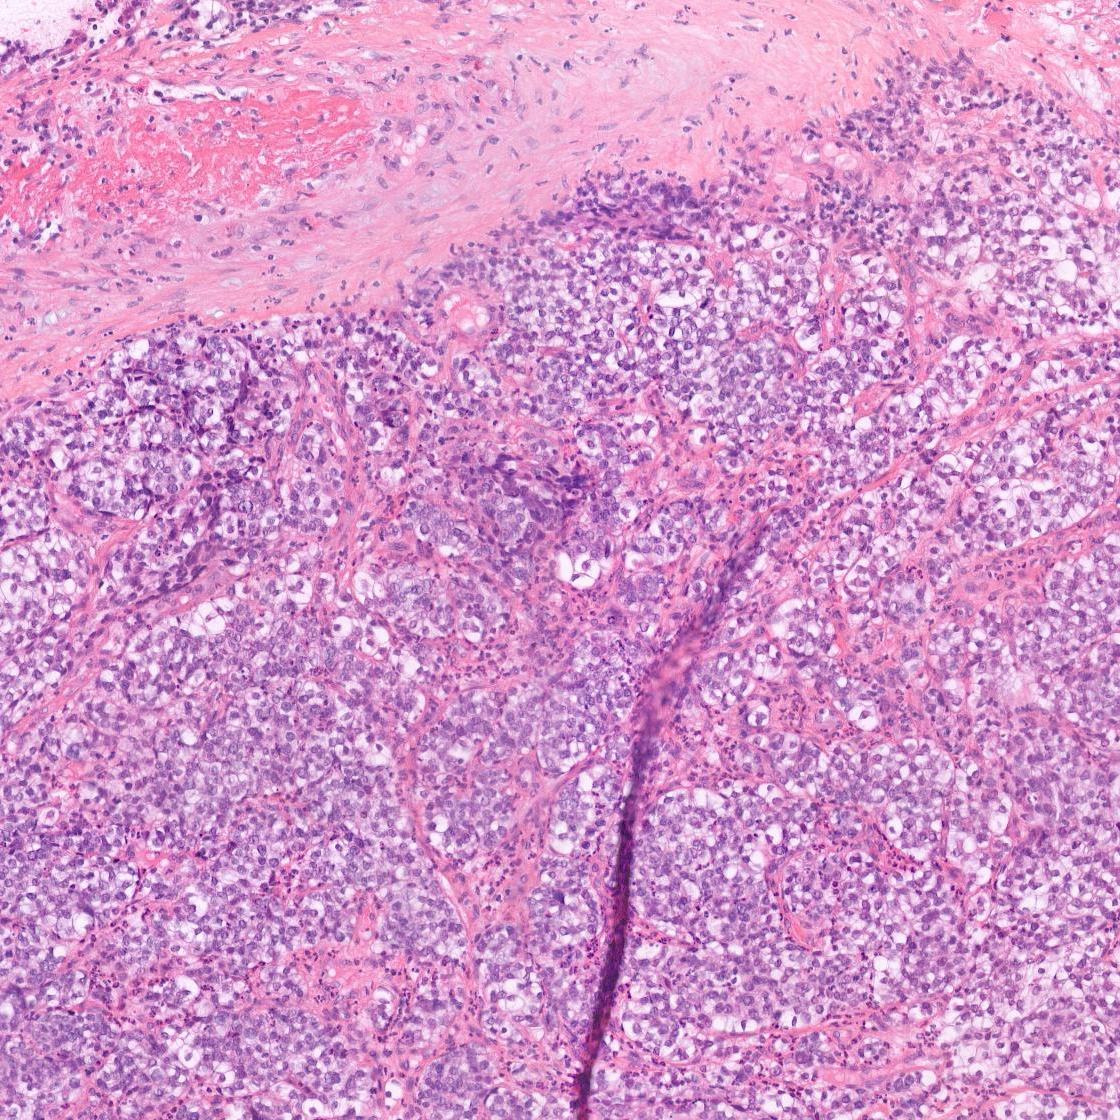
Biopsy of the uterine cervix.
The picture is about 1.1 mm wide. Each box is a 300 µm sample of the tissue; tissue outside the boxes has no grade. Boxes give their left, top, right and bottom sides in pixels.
Invasive cancer (squamous carcinoma): left=644, top=86, right=953, bottom=395; left=76, top=193, right=385, bottom=502; left=292, top=755, right=601, bottom=1064; left=927, top=709, right=1120, bottom=1018